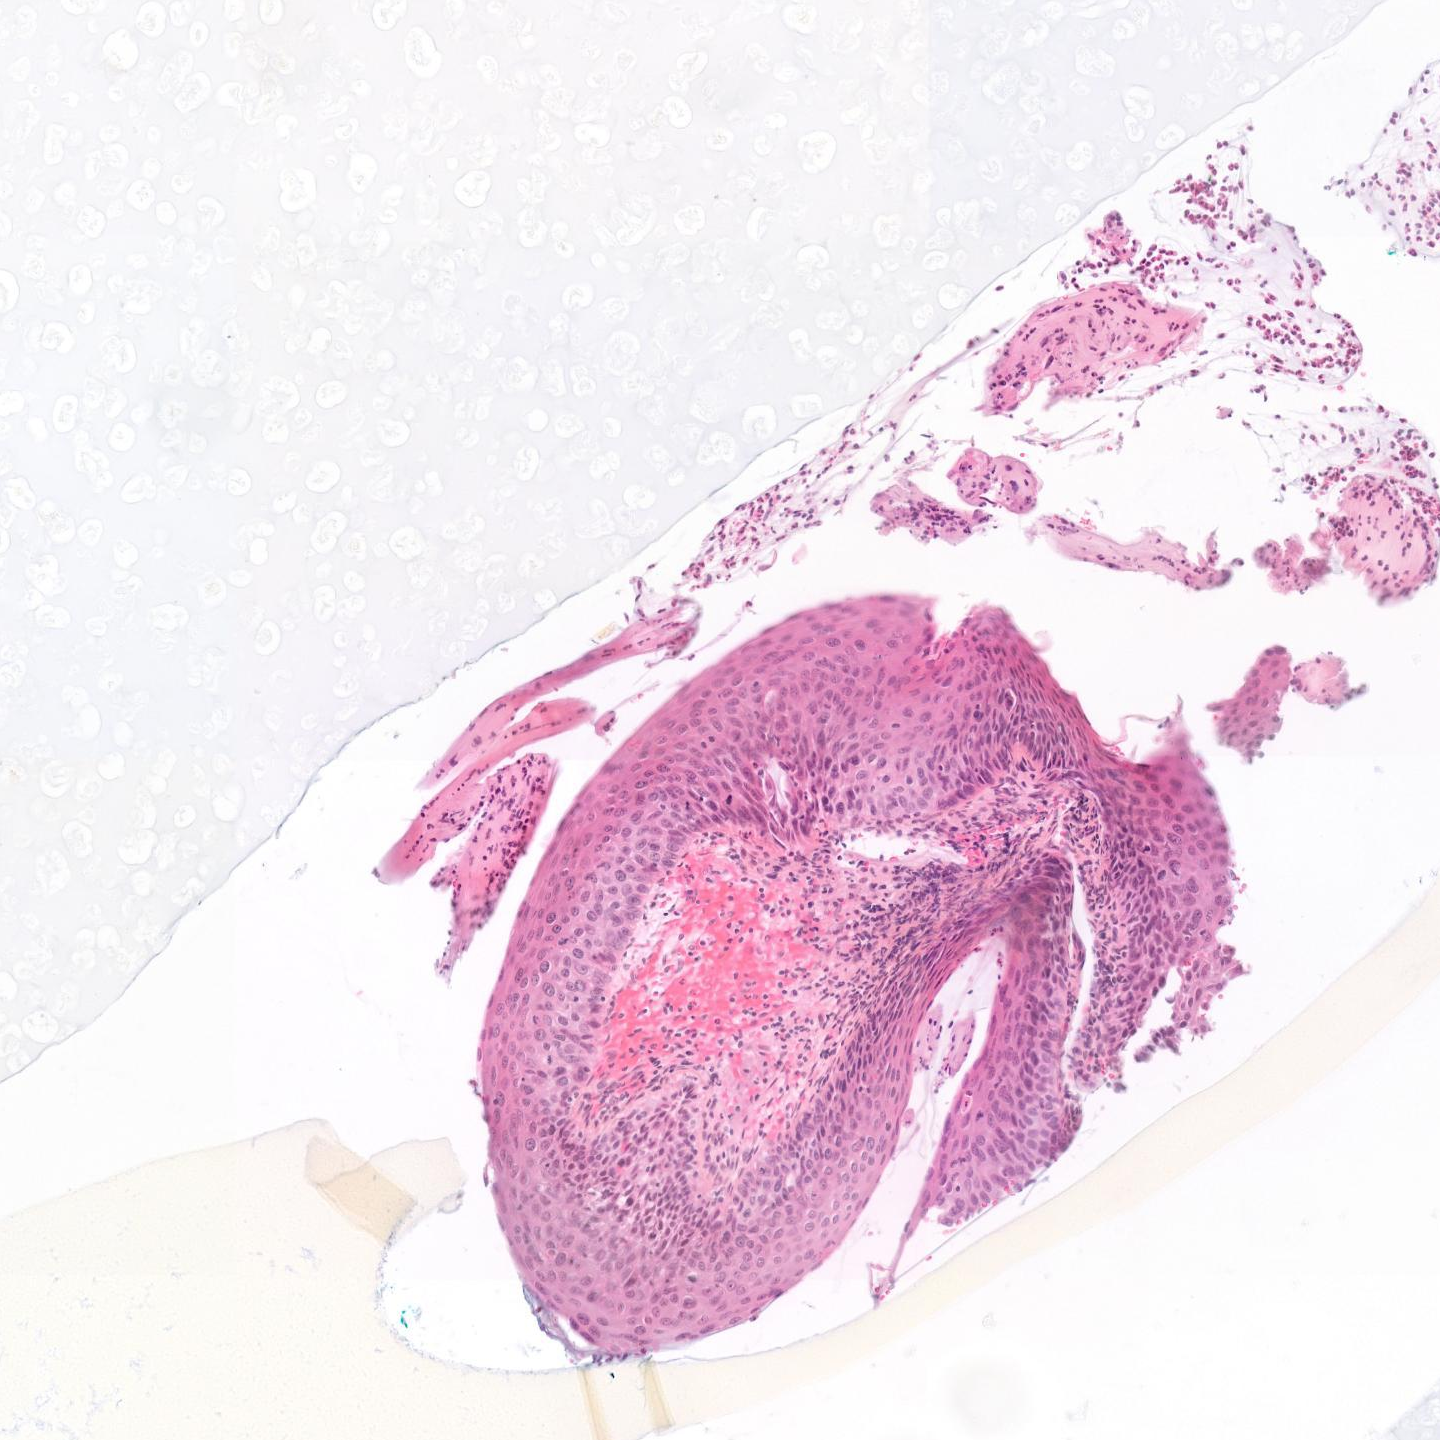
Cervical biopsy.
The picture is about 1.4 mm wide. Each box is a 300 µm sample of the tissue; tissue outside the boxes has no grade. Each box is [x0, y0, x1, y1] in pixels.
High-grade squamous intraepithelial lesion: [541, 567, 851, 876]; [824, 526, 1134, 835]; [1046, 687, 1356, 996]; [422, 903, 732, 1212]; [694, 935, 1004, 1244]